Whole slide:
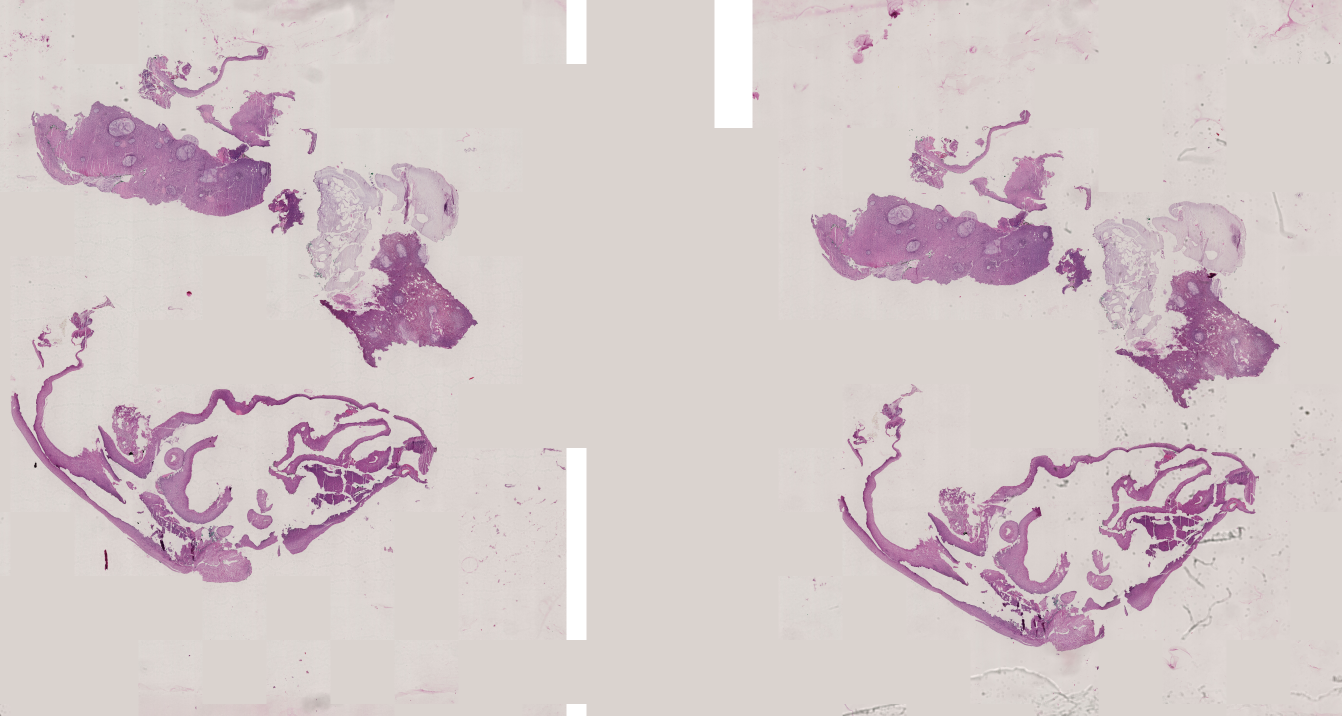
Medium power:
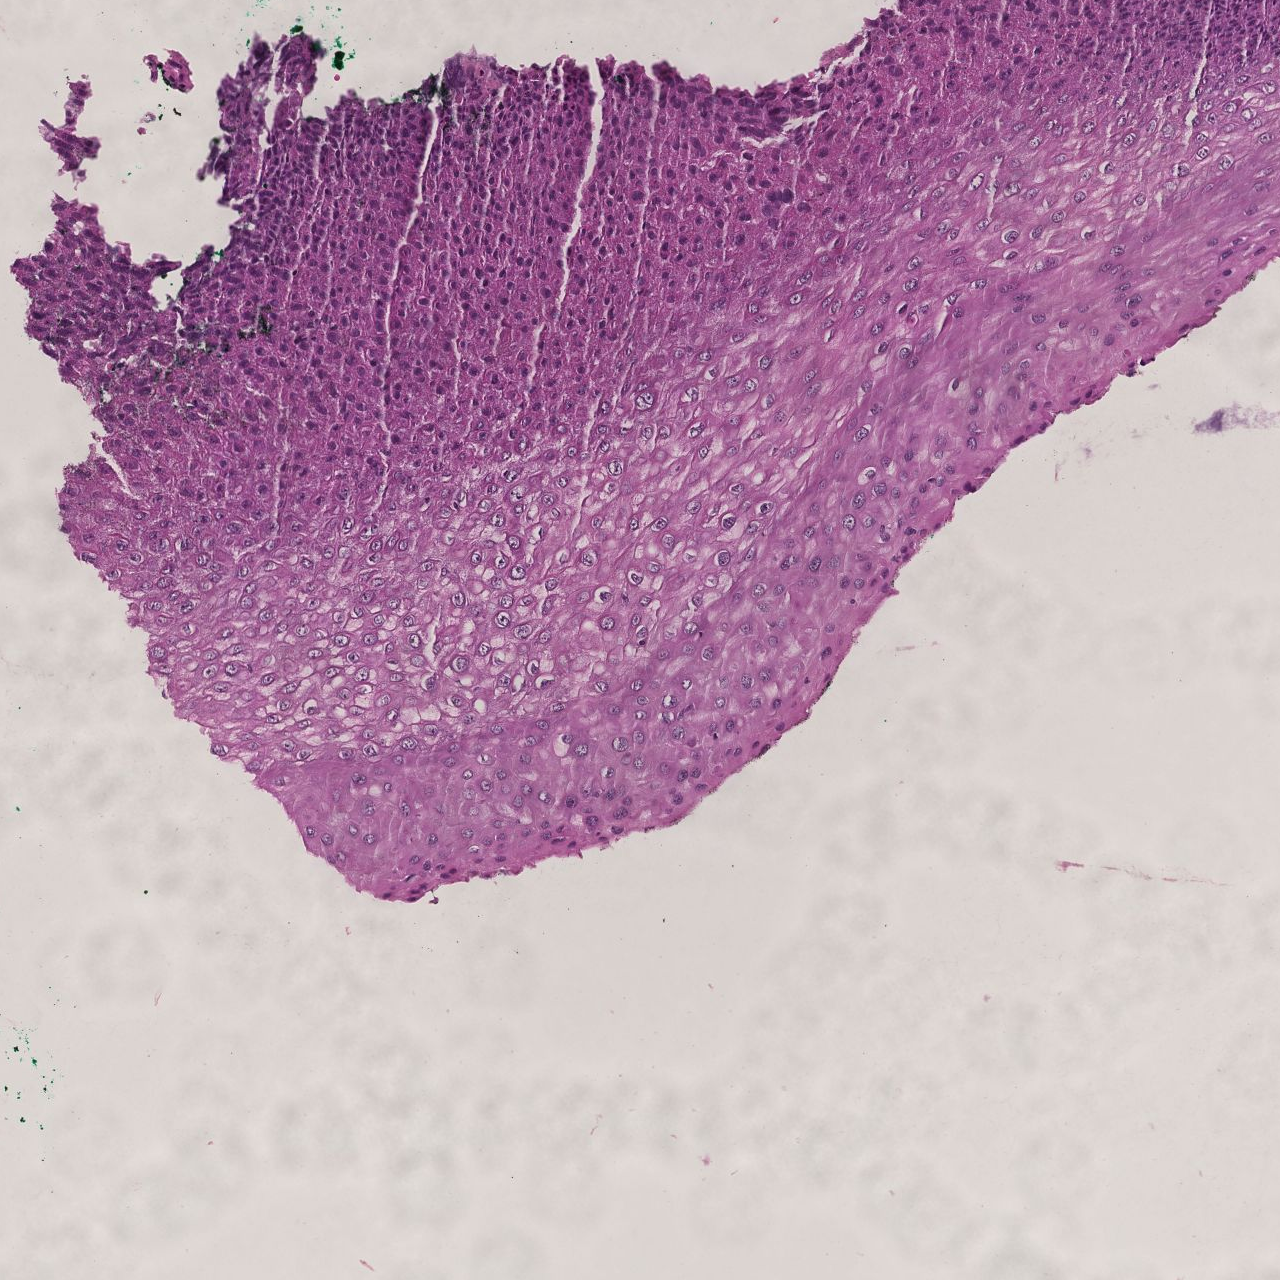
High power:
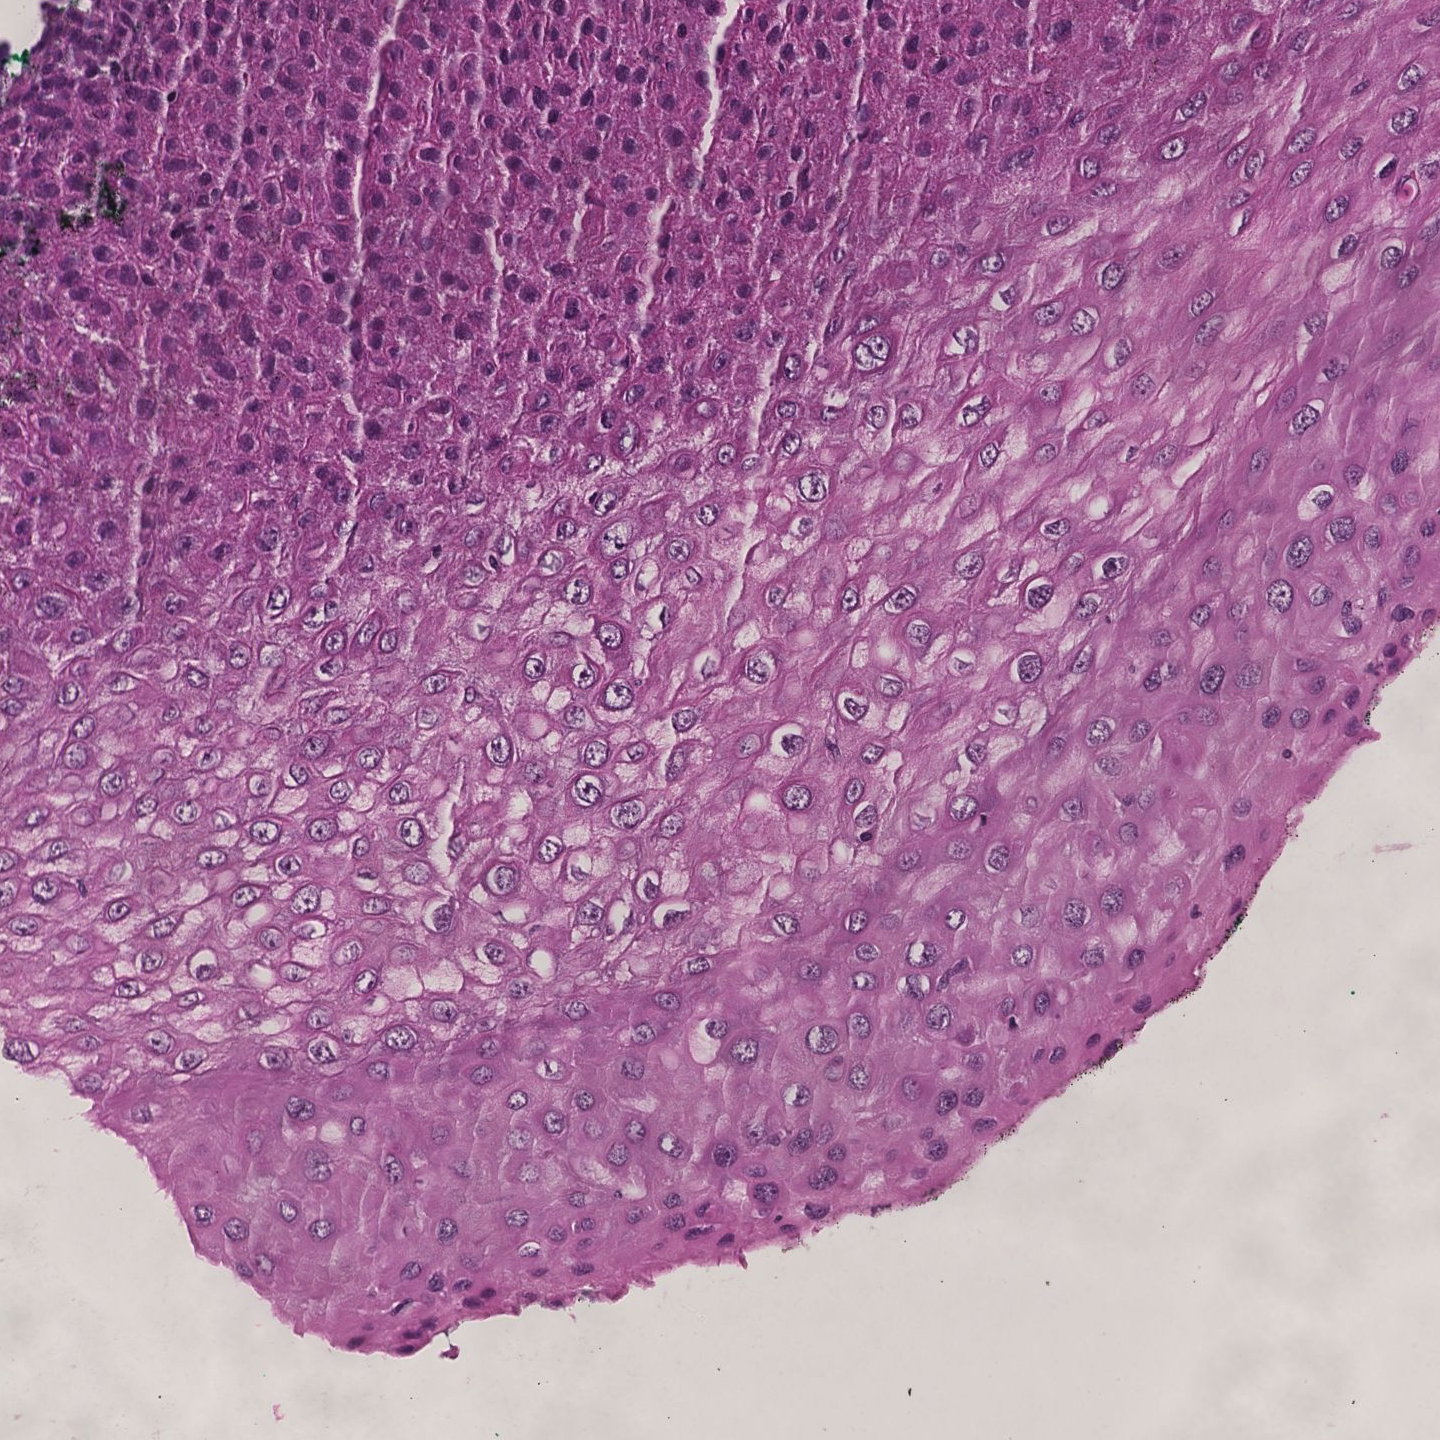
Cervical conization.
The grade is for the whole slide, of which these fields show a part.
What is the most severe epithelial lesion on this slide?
LSIL (low-grade squamous intraepithelial lesion).